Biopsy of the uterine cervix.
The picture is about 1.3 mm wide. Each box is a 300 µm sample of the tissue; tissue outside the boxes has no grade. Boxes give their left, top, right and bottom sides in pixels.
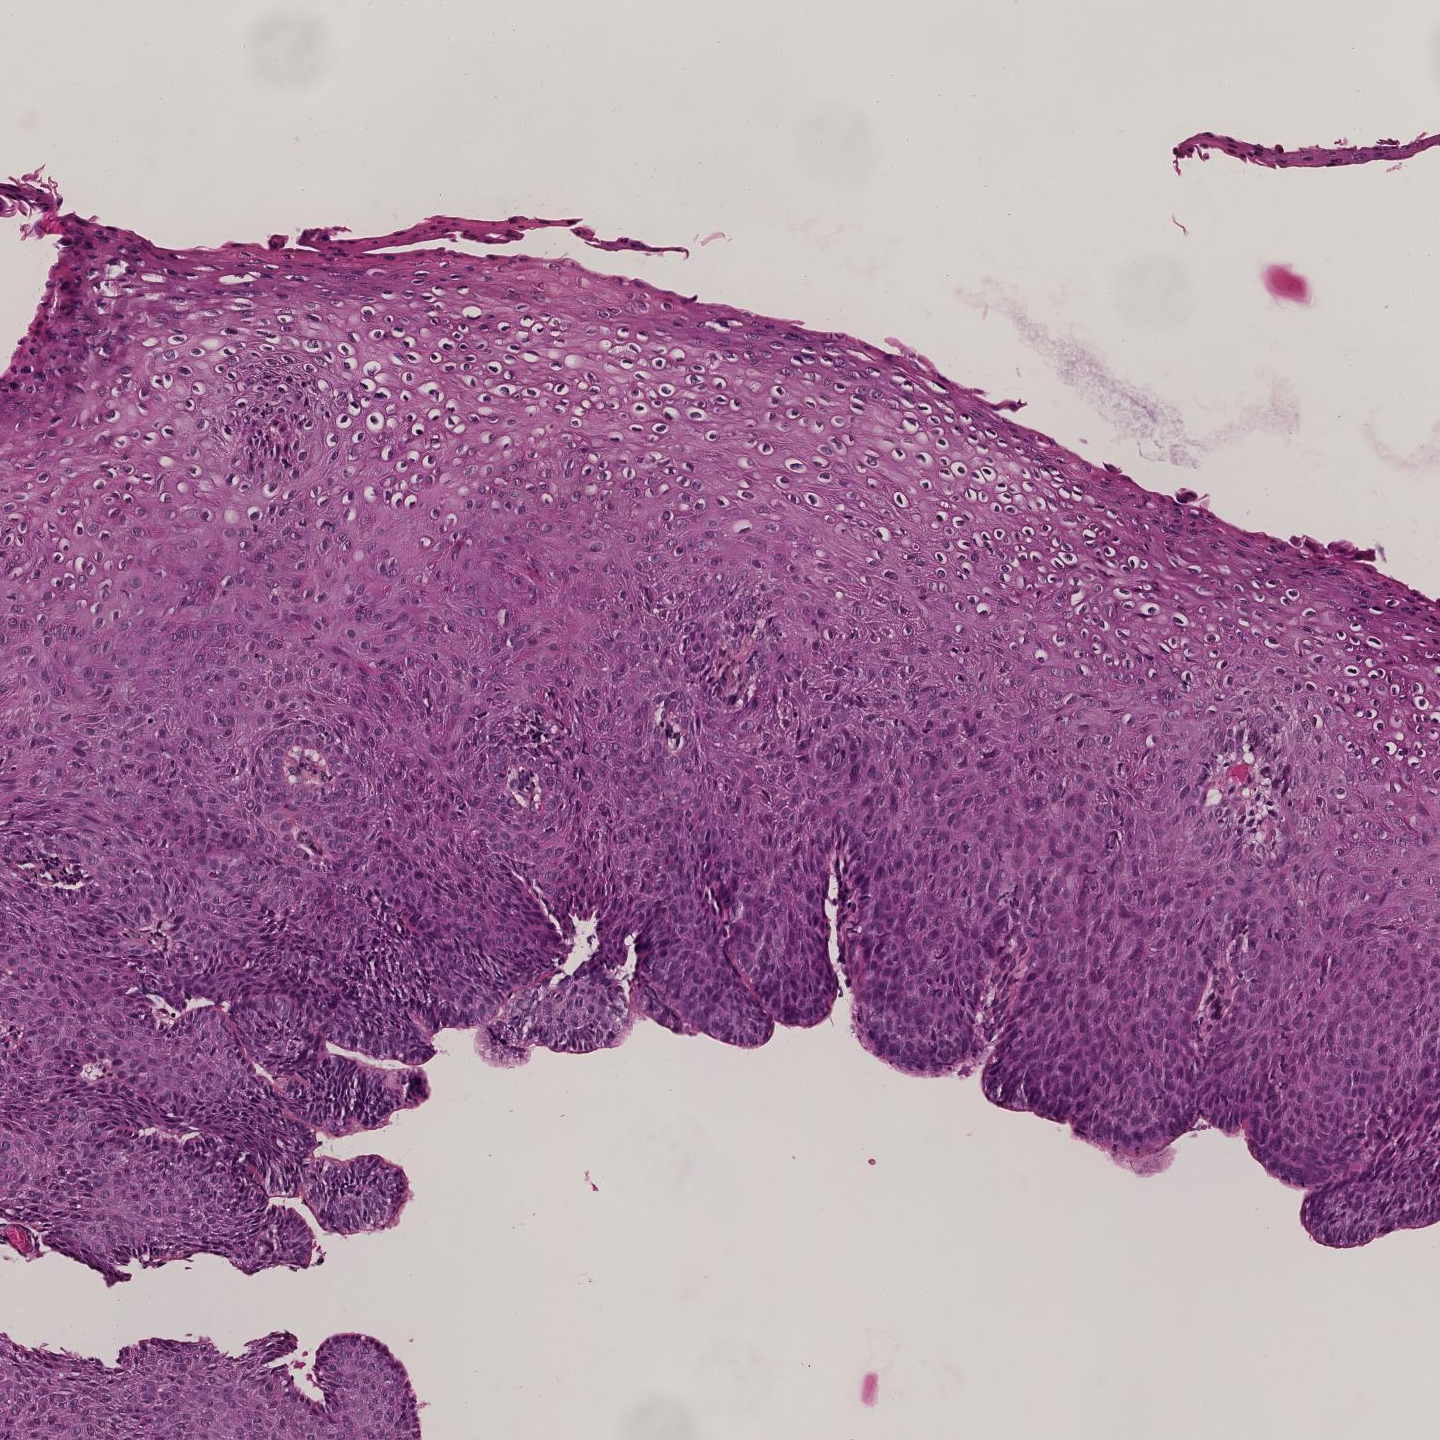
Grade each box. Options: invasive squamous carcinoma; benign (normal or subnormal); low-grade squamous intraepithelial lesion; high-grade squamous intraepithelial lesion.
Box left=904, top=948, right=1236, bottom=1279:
High-grade squamous intraepithelial lesion.